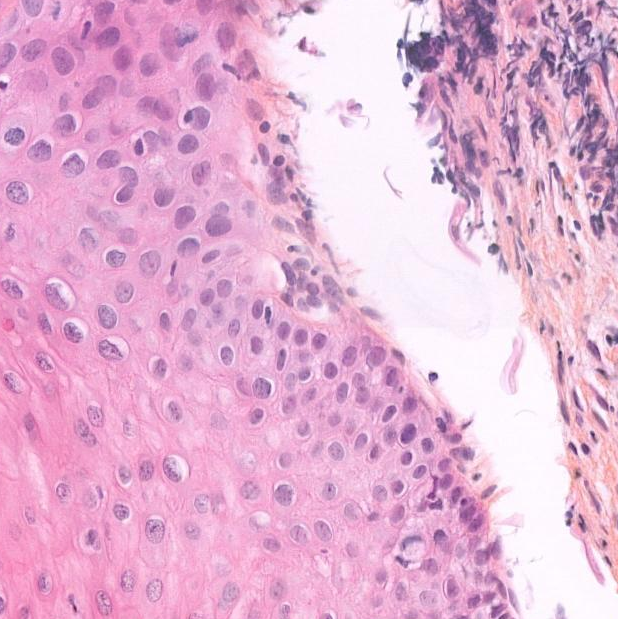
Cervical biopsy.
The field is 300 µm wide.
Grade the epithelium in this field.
Low-grade squamous intraepithelial lesion.